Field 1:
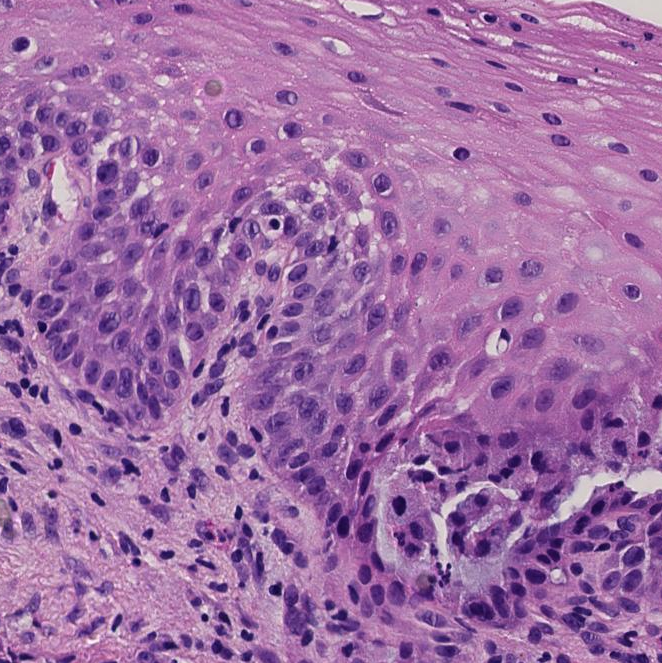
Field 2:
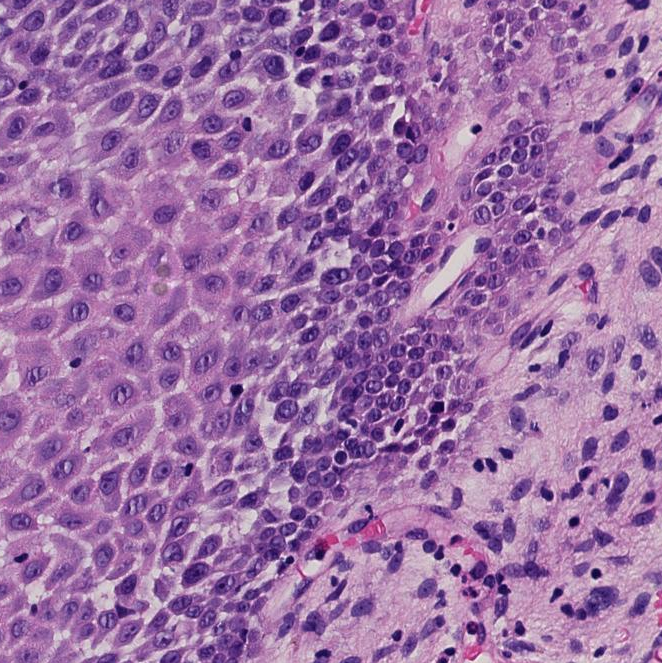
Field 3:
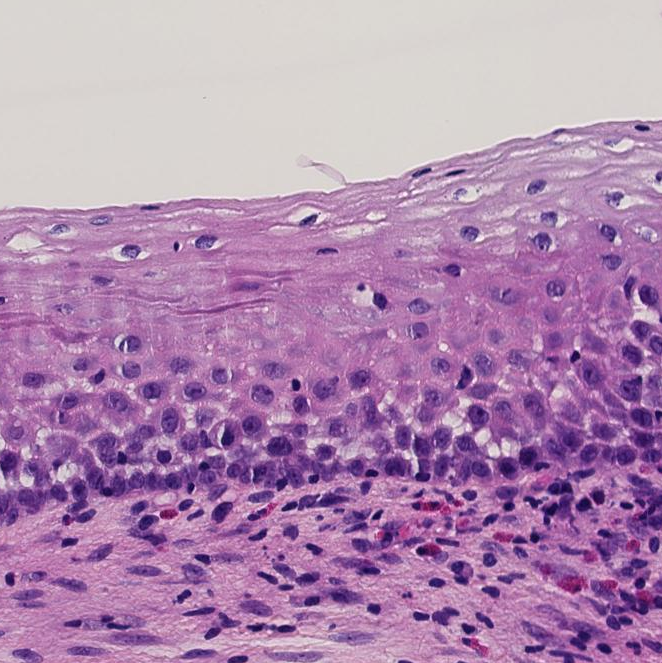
Biopsy of the uterine cervix.
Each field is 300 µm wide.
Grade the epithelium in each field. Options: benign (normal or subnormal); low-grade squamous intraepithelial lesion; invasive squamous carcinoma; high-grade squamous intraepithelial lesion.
Field 1: benign (normal or subnormal).
Field 2: benign (normal or subnormal).
Field 3: benign (normal or subnormal).